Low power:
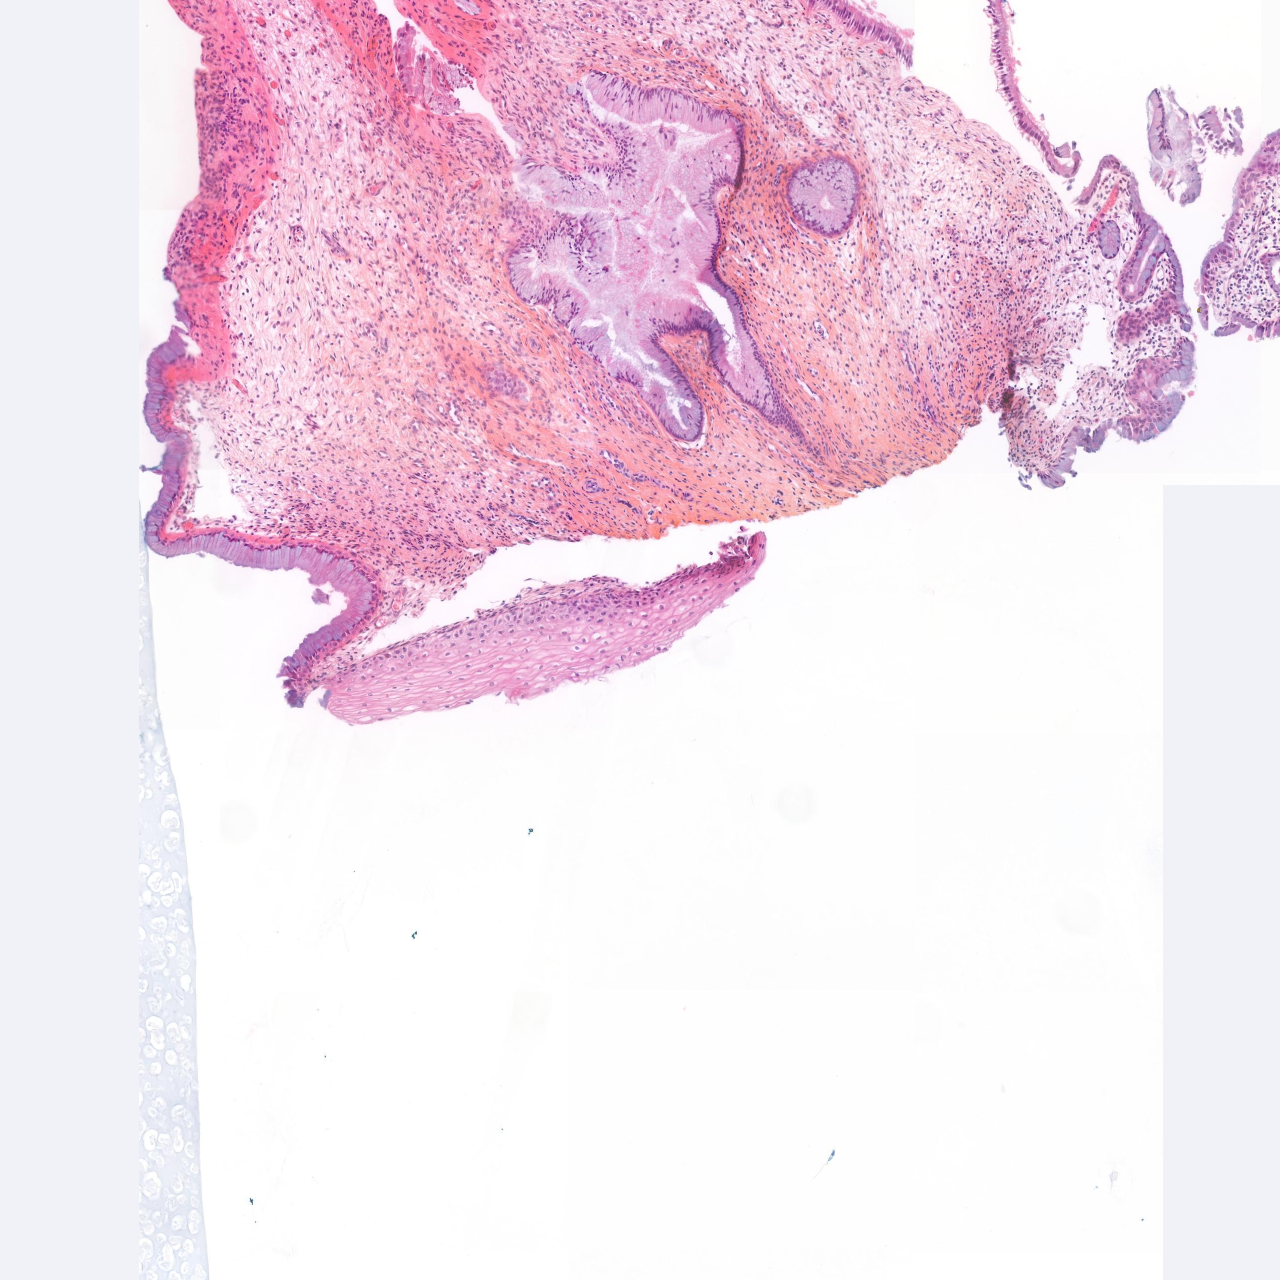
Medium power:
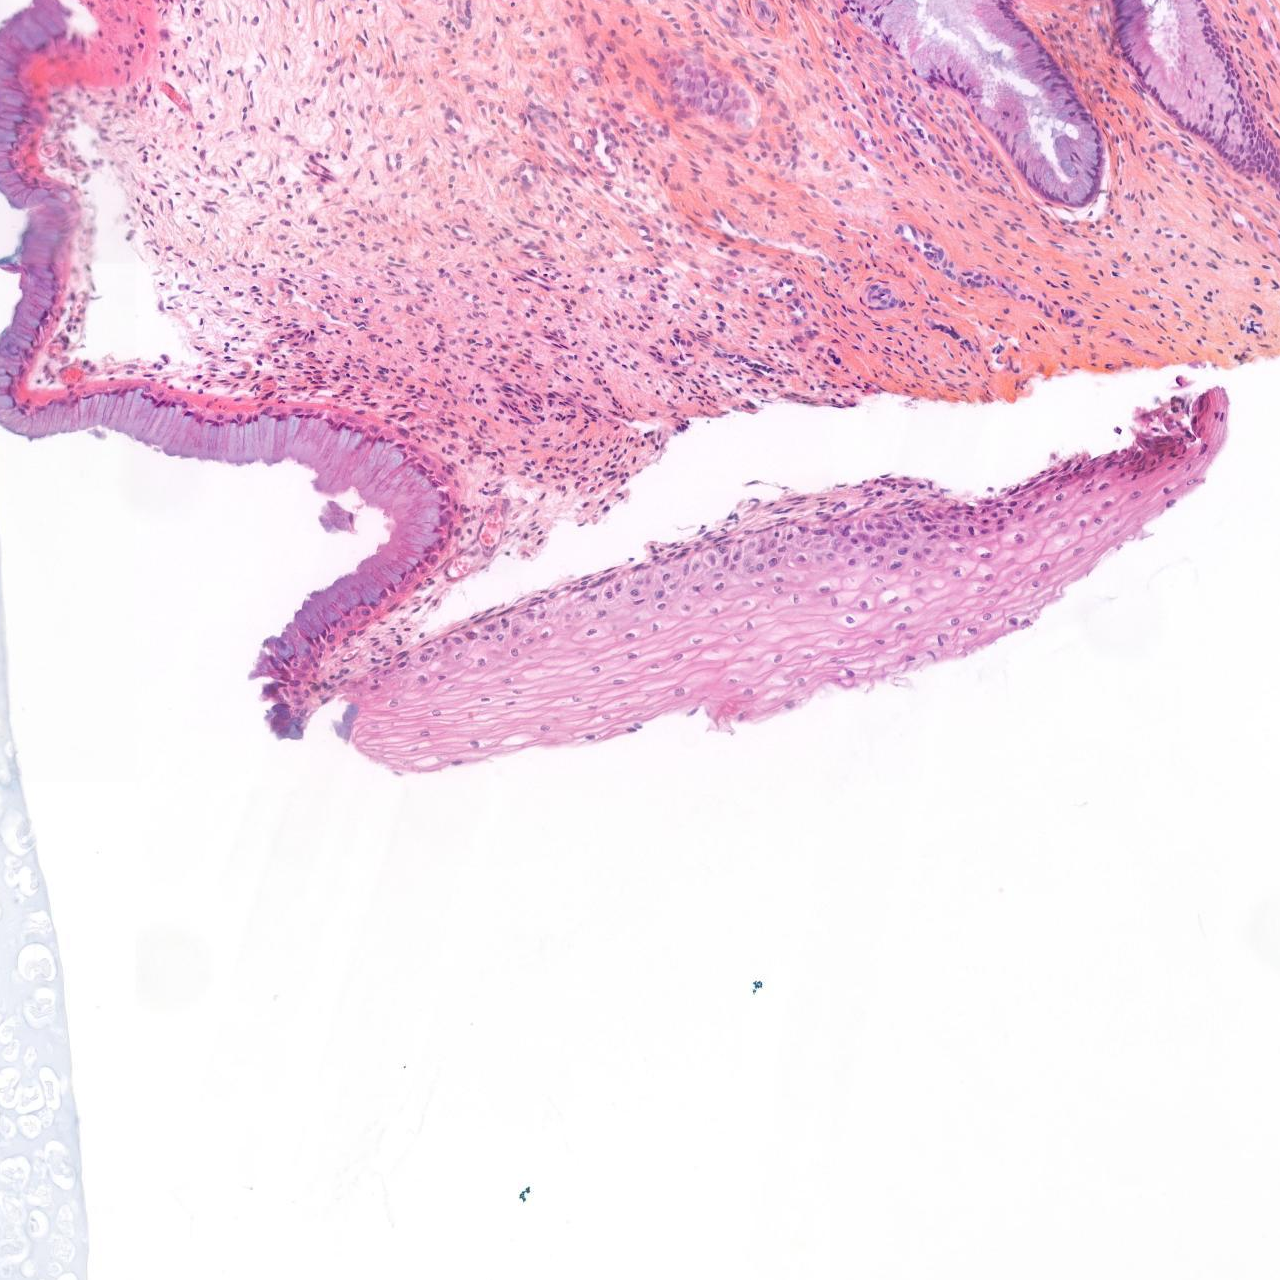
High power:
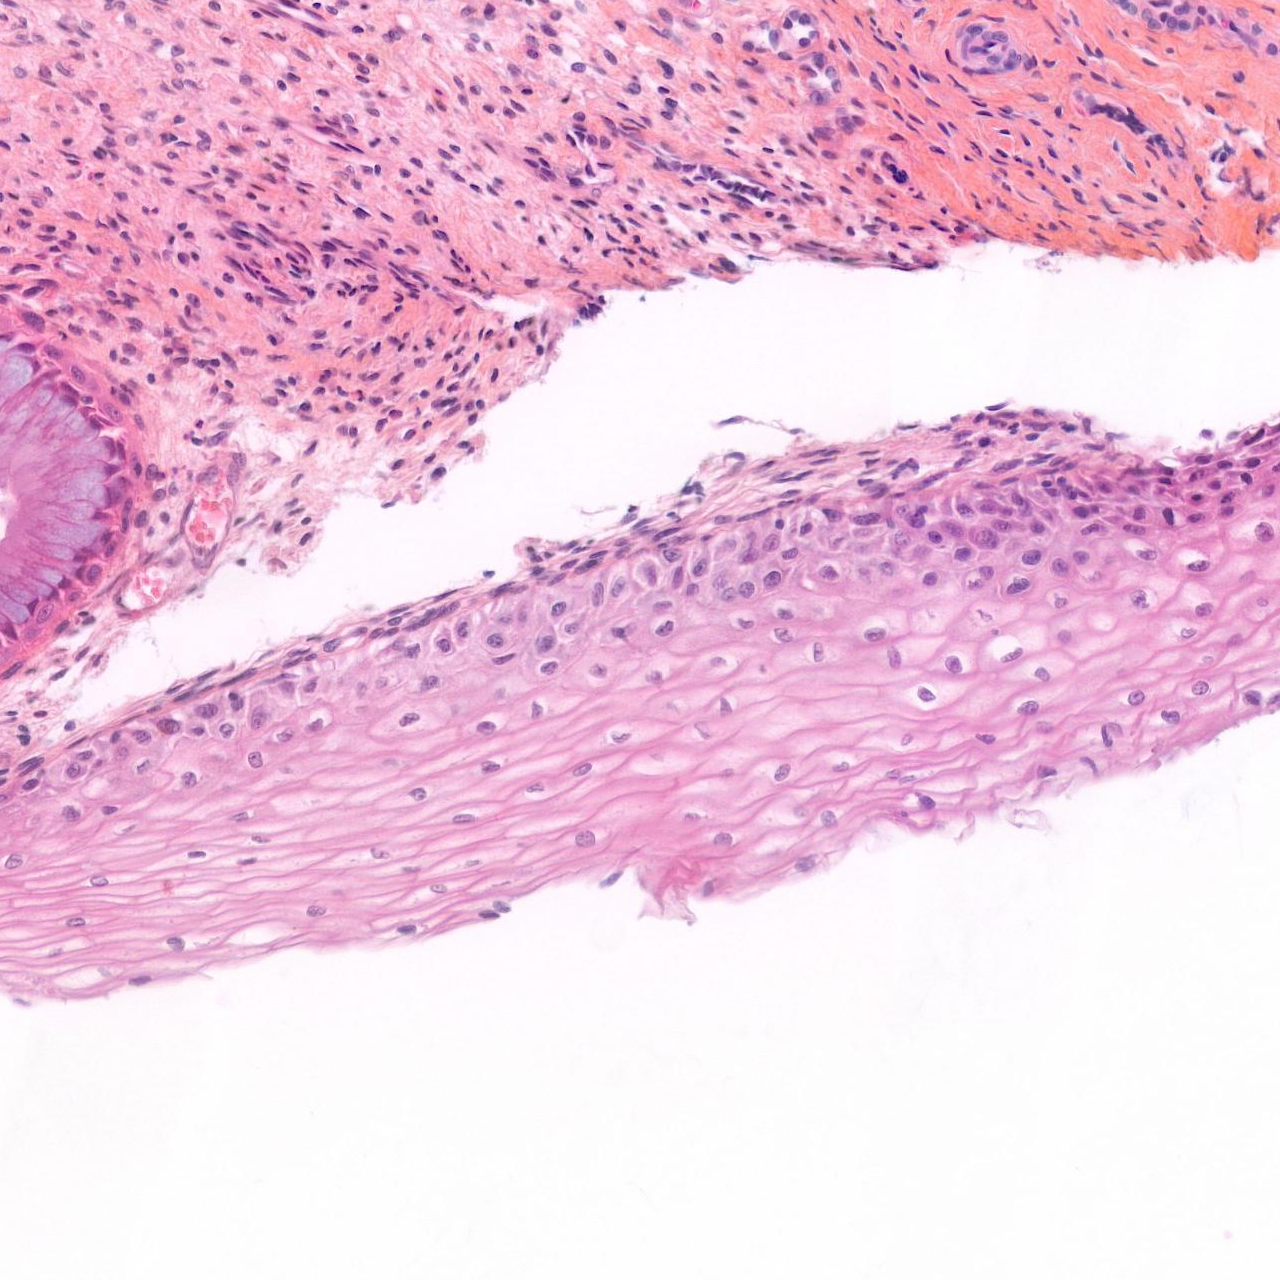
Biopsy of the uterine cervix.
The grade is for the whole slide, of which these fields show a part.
Benign.